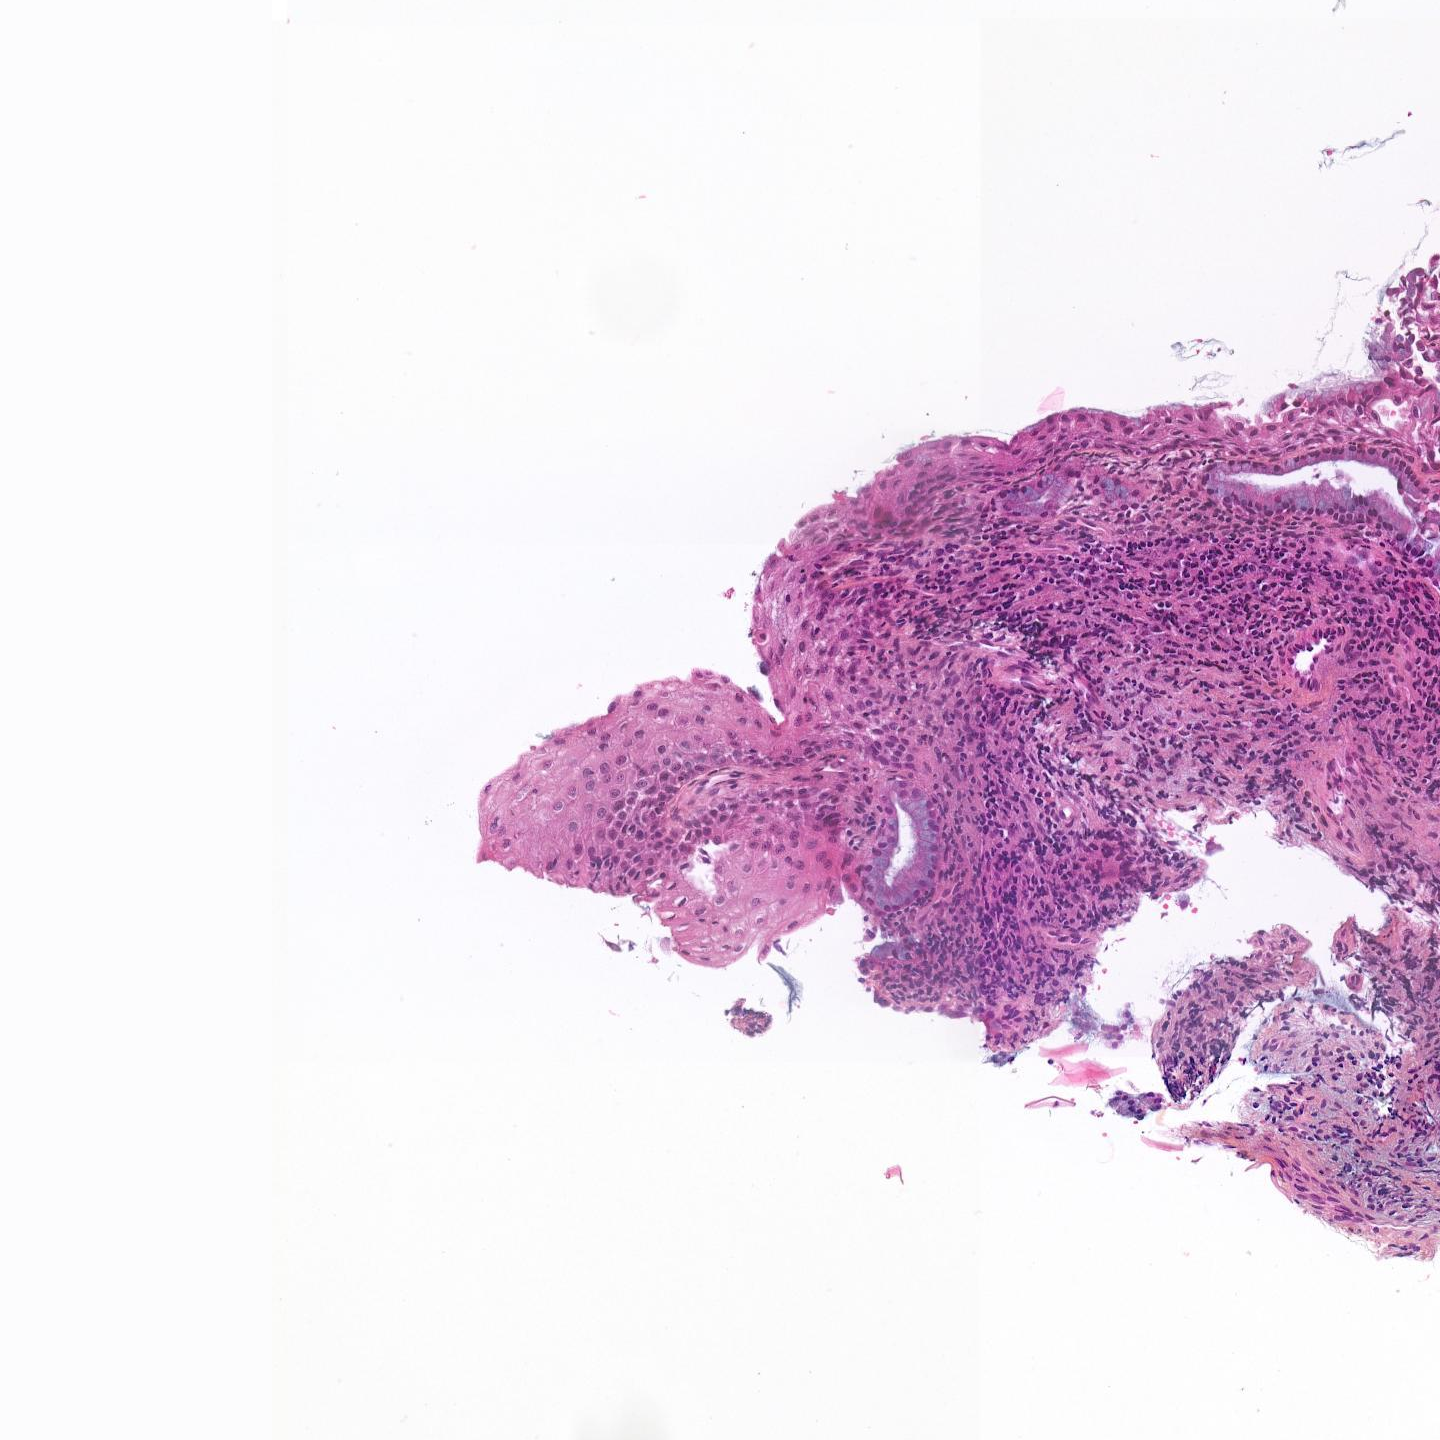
Biopsy of the uterine cervix.
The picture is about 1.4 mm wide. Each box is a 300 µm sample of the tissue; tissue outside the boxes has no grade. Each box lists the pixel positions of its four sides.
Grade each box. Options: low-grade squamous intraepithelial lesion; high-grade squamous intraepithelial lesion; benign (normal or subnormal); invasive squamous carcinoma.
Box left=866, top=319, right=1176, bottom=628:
Benign (normal or subnormal).
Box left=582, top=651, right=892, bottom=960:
Benign (normal or subnormal).